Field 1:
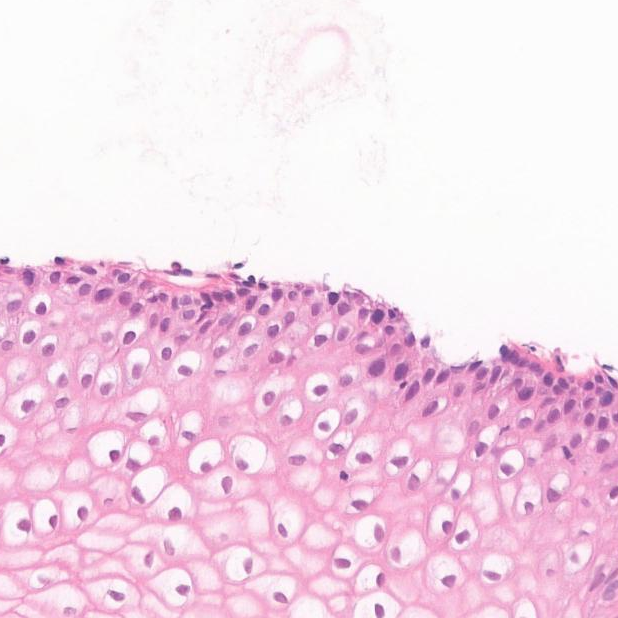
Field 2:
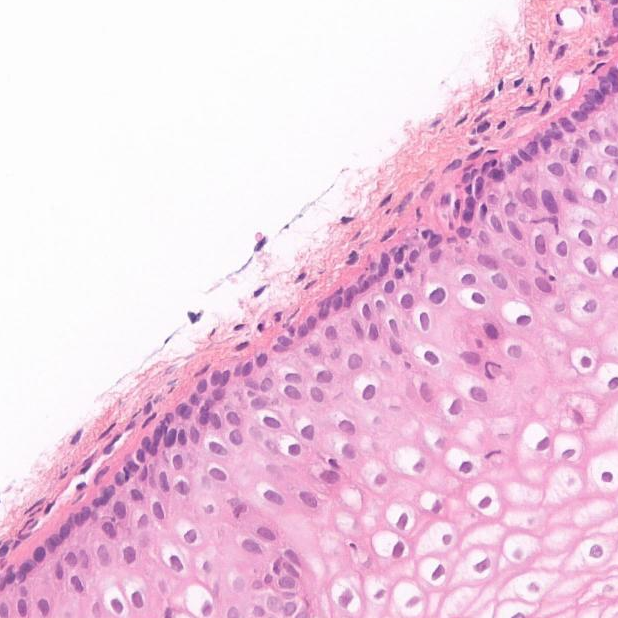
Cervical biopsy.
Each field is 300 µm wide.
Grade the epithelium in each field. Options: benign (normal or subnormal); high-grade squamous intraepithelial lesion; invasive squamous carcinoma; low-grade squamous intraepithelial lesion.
Field 1: benign (normal or subnormal).
Field 2: benign (normal or subnormal).